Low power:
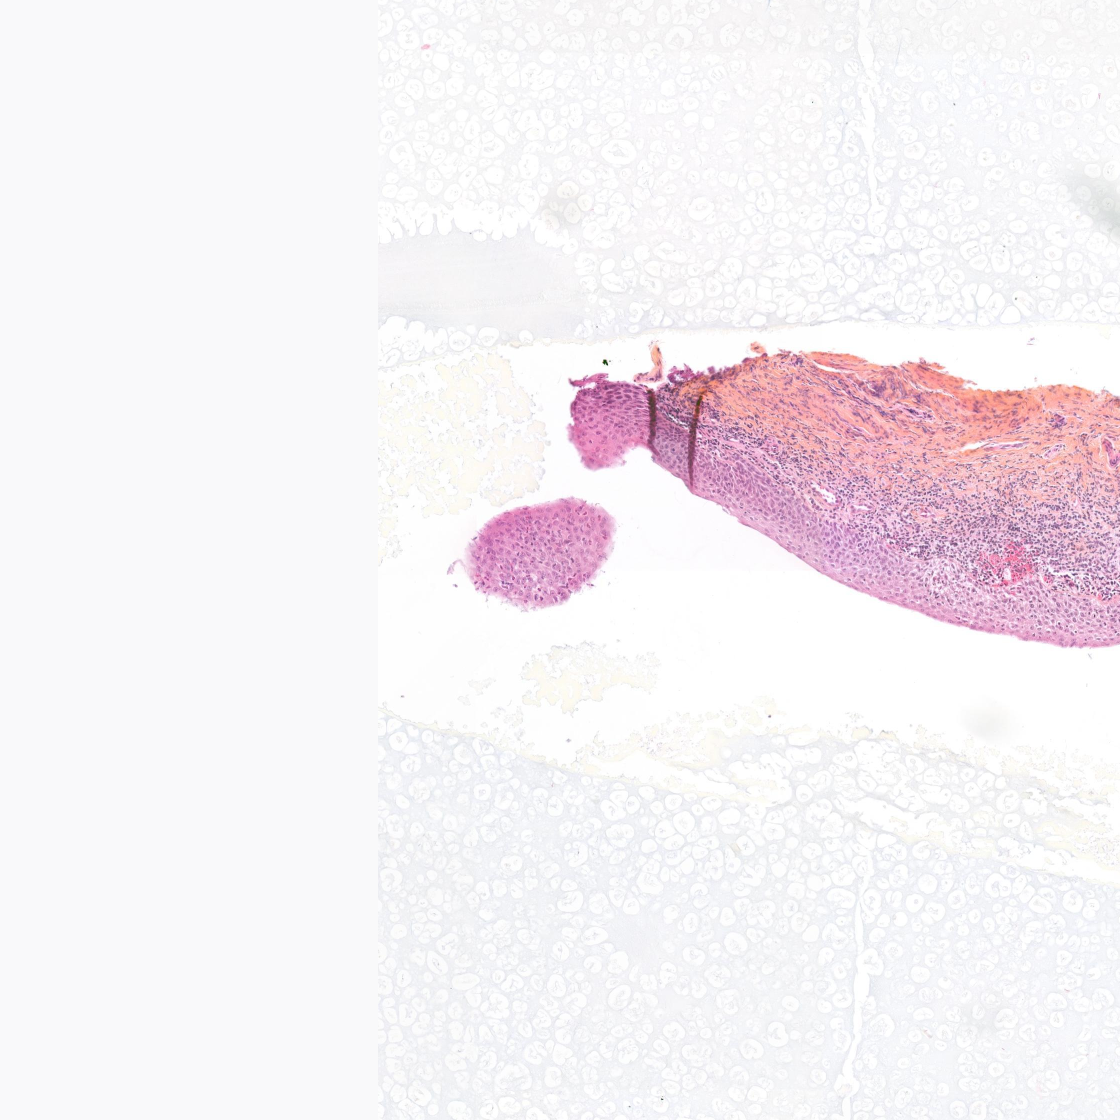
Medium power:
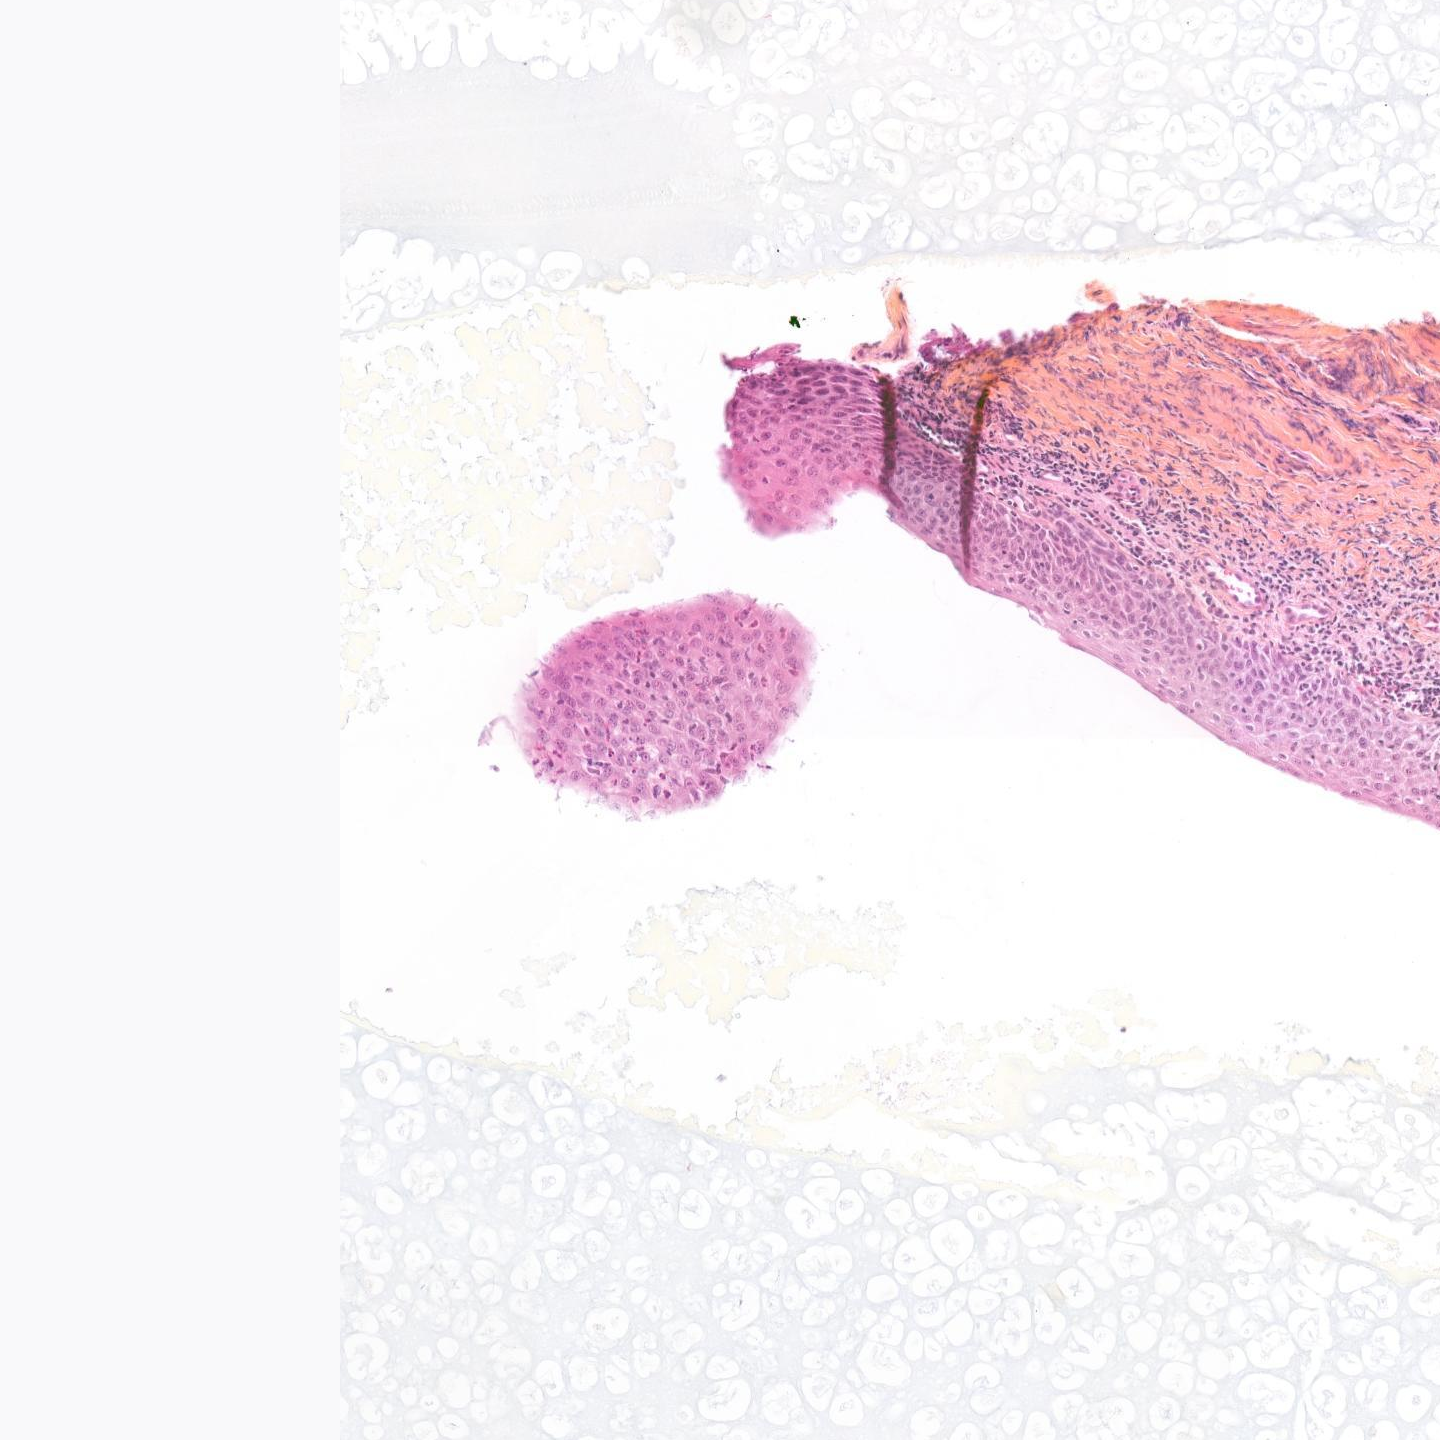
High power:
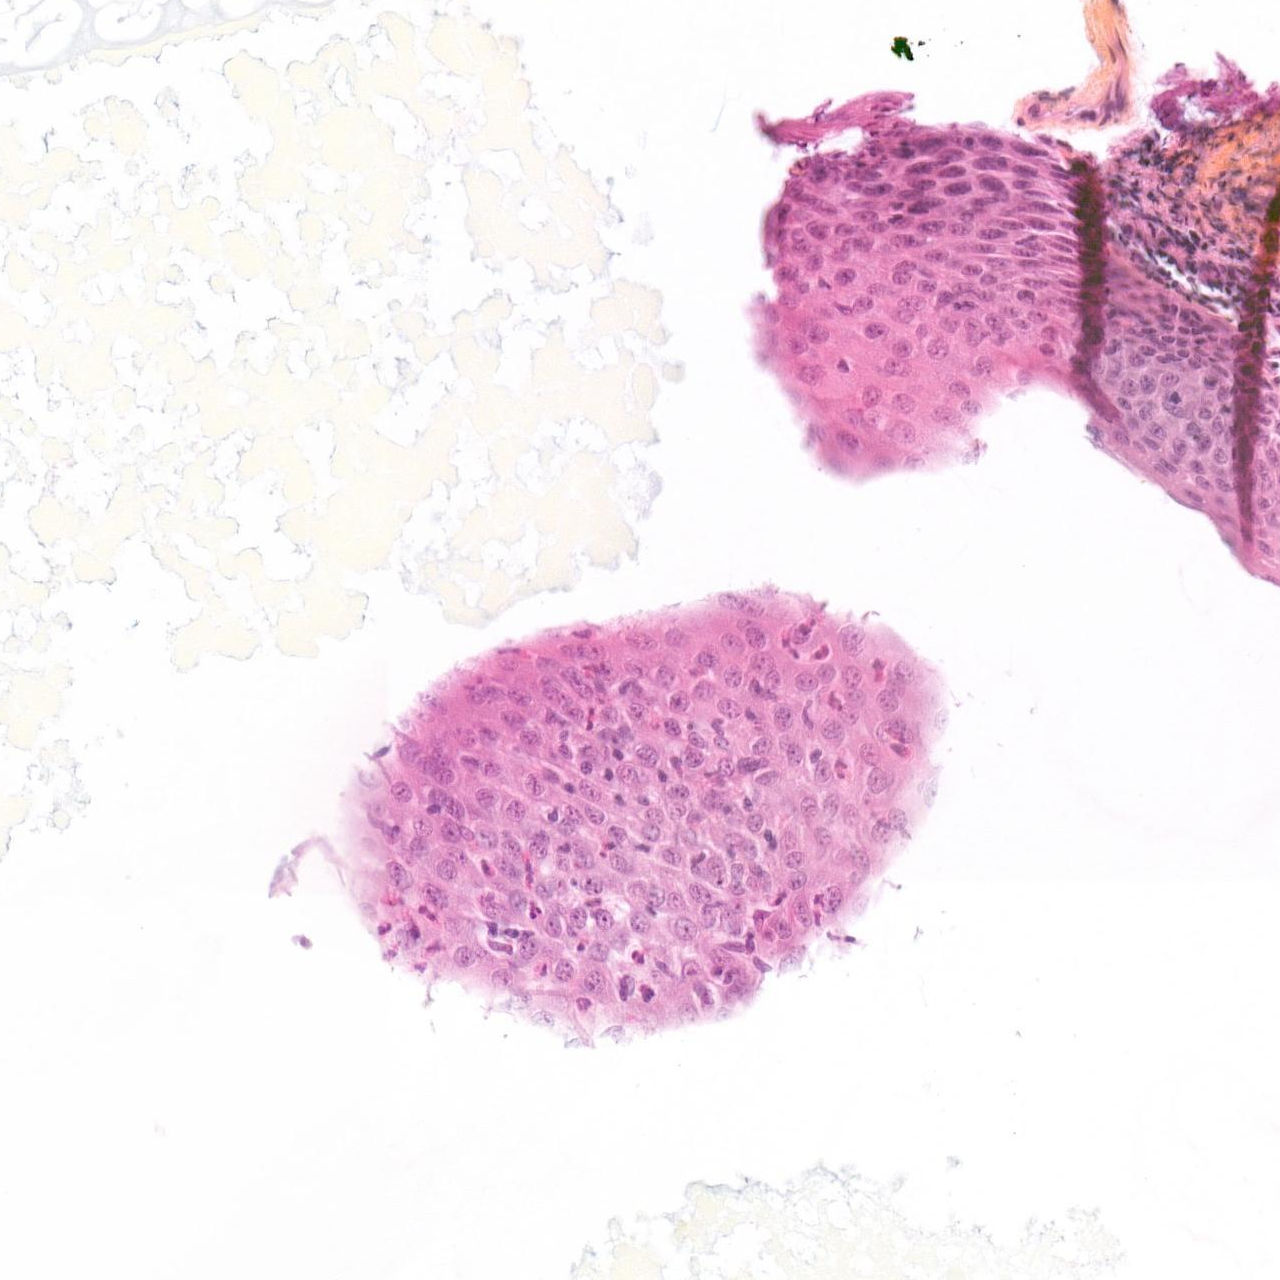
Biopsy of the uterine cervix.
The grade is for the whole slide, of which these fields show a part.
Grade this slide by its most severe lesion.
Most severe finding on the slide: high-grade squamous intraepithelial lesion.